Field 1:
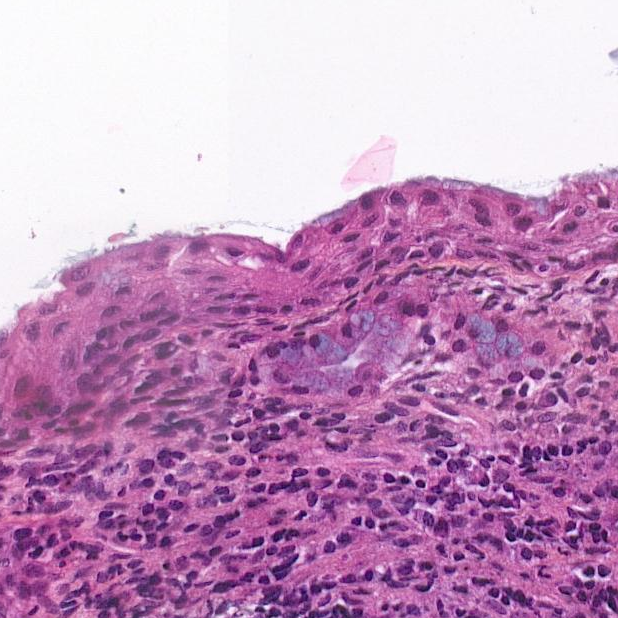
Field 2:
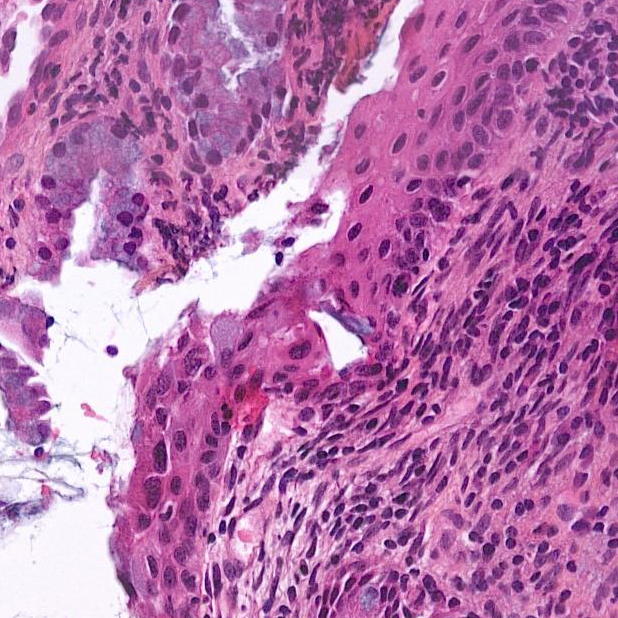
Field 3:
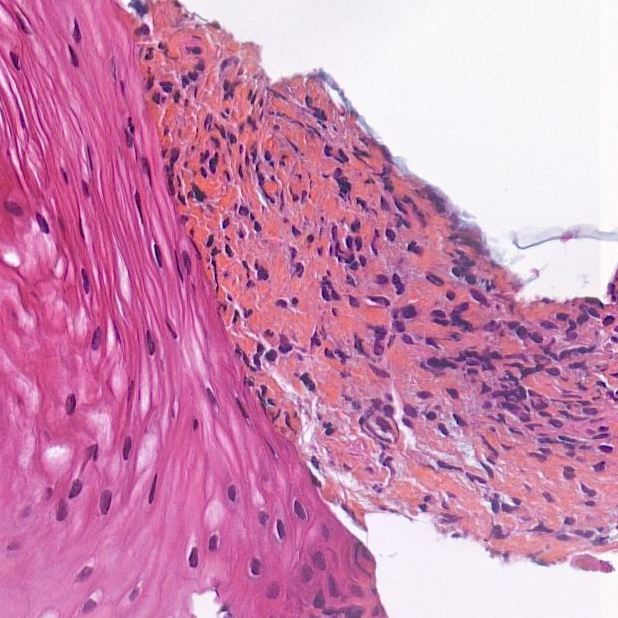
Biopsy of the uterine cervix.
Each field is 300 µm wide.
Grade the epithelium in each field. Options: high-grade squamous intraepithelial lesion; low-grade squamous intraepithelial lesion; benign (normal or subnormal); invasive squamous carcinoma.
Field 1: benign (normal or subnormal).
Field 2: benign (normal or subnormal).
Field 3: benign (normal or subnormal).